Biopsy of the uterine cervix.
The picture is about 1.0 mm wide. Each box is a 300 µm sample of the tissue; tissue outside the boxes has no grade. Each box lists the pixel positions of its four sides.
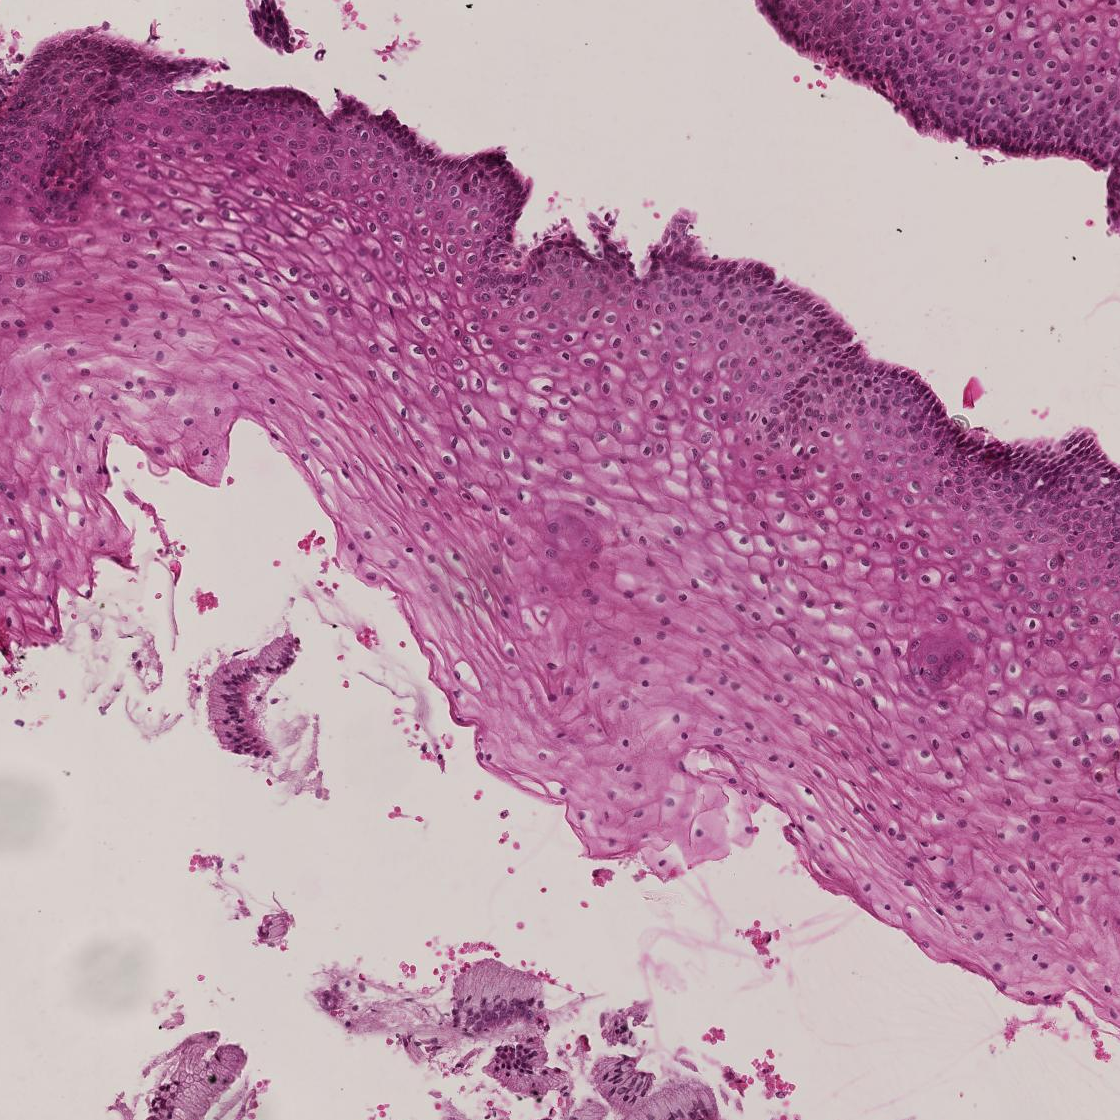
Benign: left=571, top=466, right=902, bottom=797